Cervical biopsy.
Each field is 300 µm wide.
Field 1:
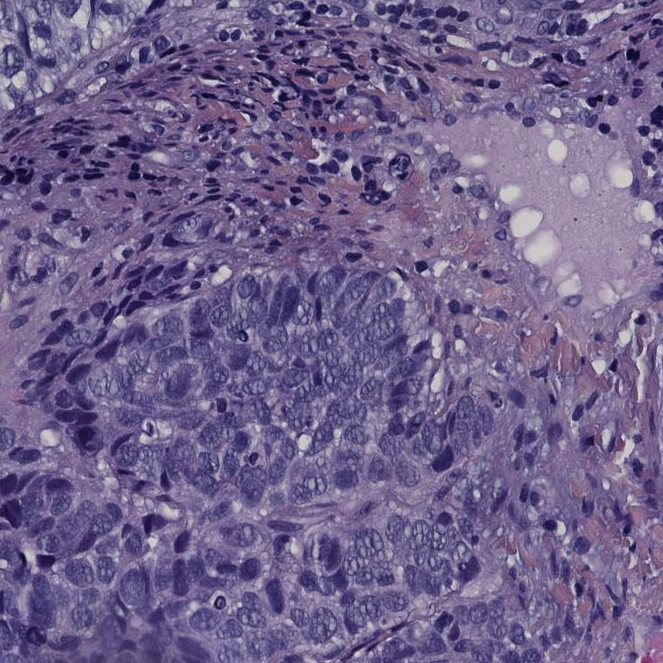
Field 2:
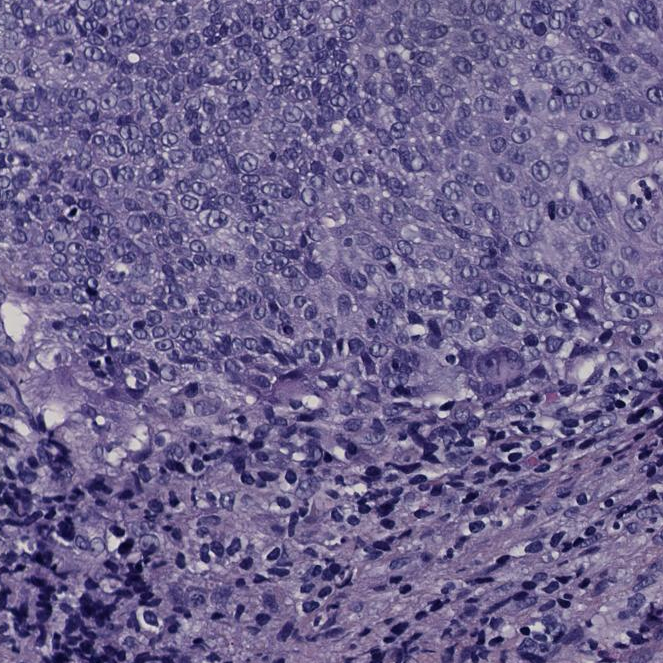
Field 1: invasive squamous carcinoma.
Field 2: invasive squamous carcinoma.